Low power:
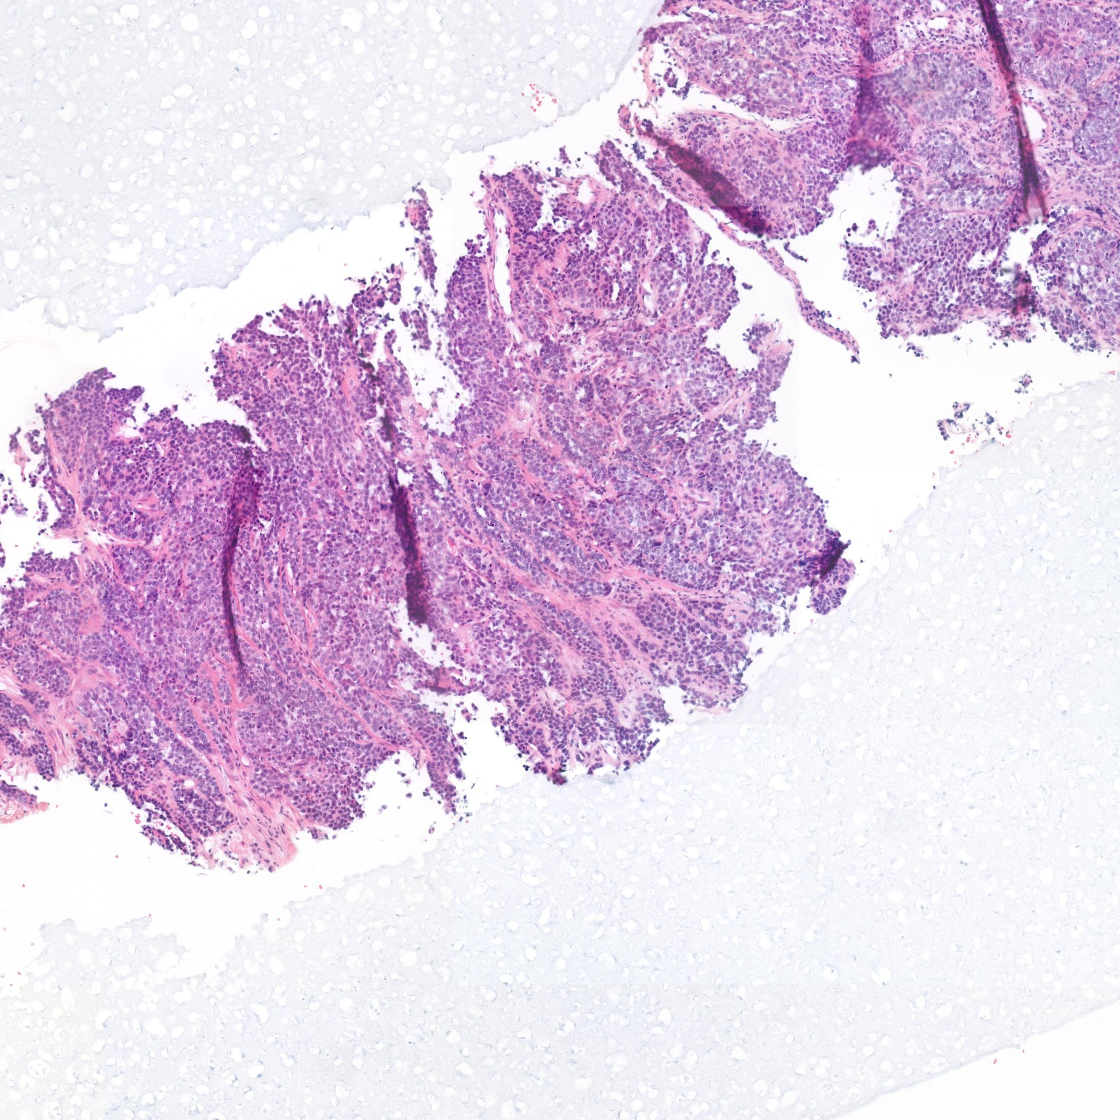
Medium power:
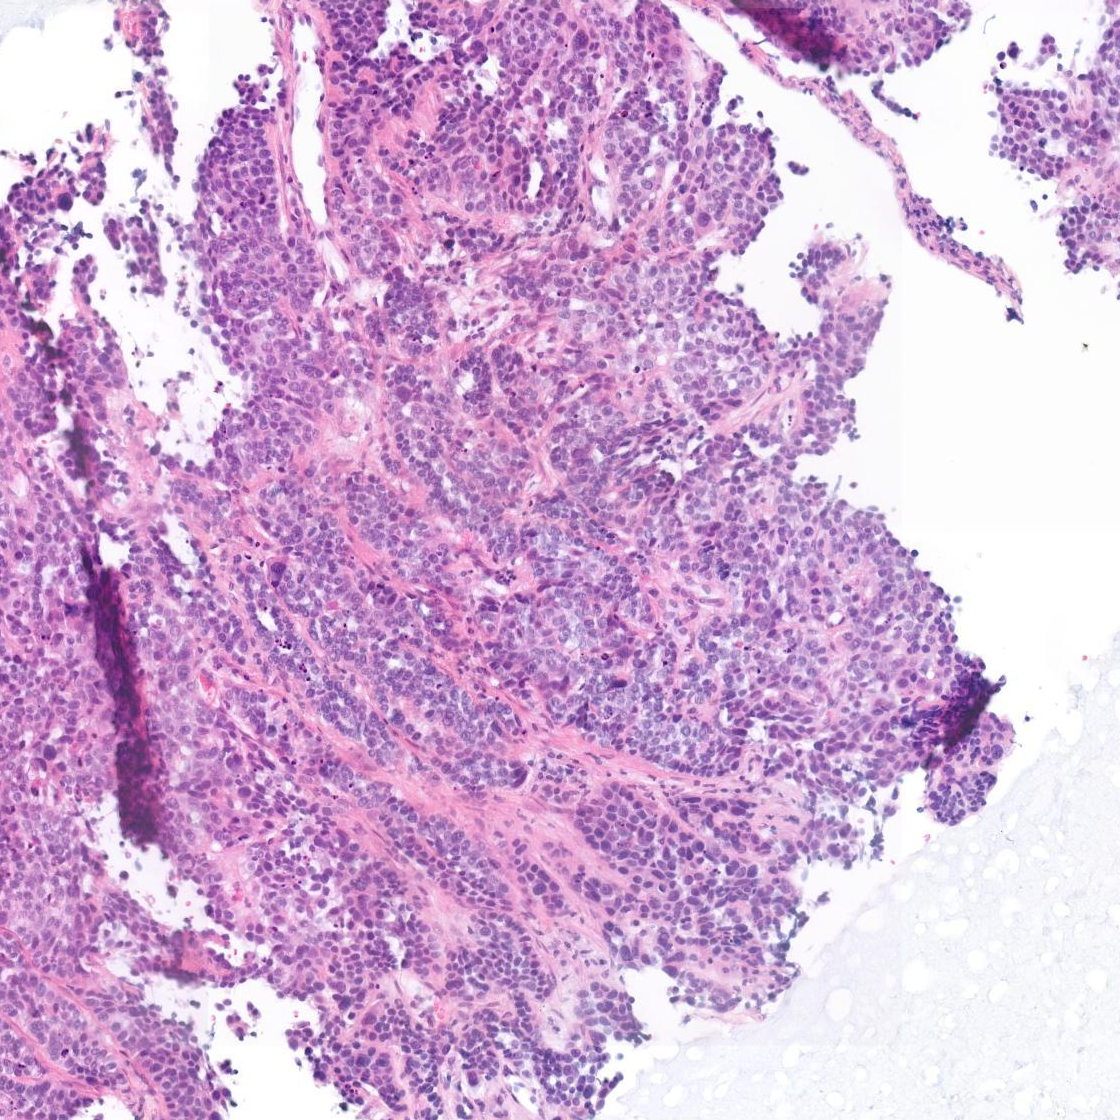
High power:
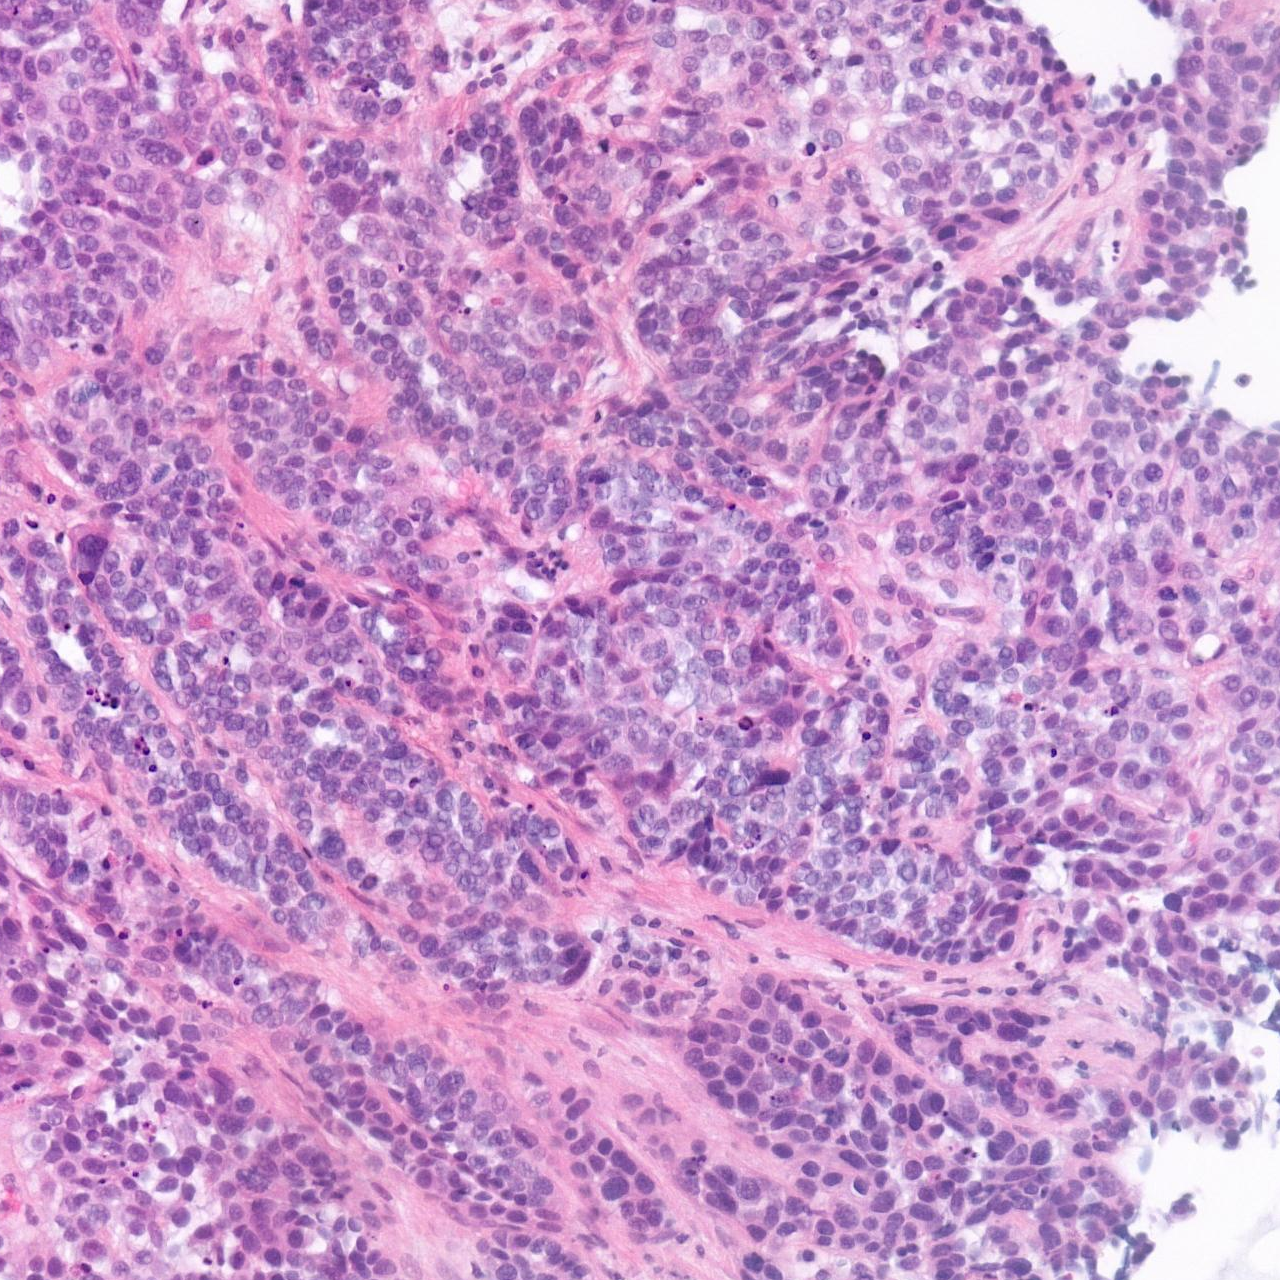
Cervical biopsy.
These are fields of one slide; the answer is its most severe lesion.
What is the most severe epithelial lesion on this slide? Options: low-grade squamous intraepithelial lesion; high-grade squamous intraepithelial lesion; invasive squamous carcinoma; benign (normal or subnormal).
Invasive squamous carcinoma.